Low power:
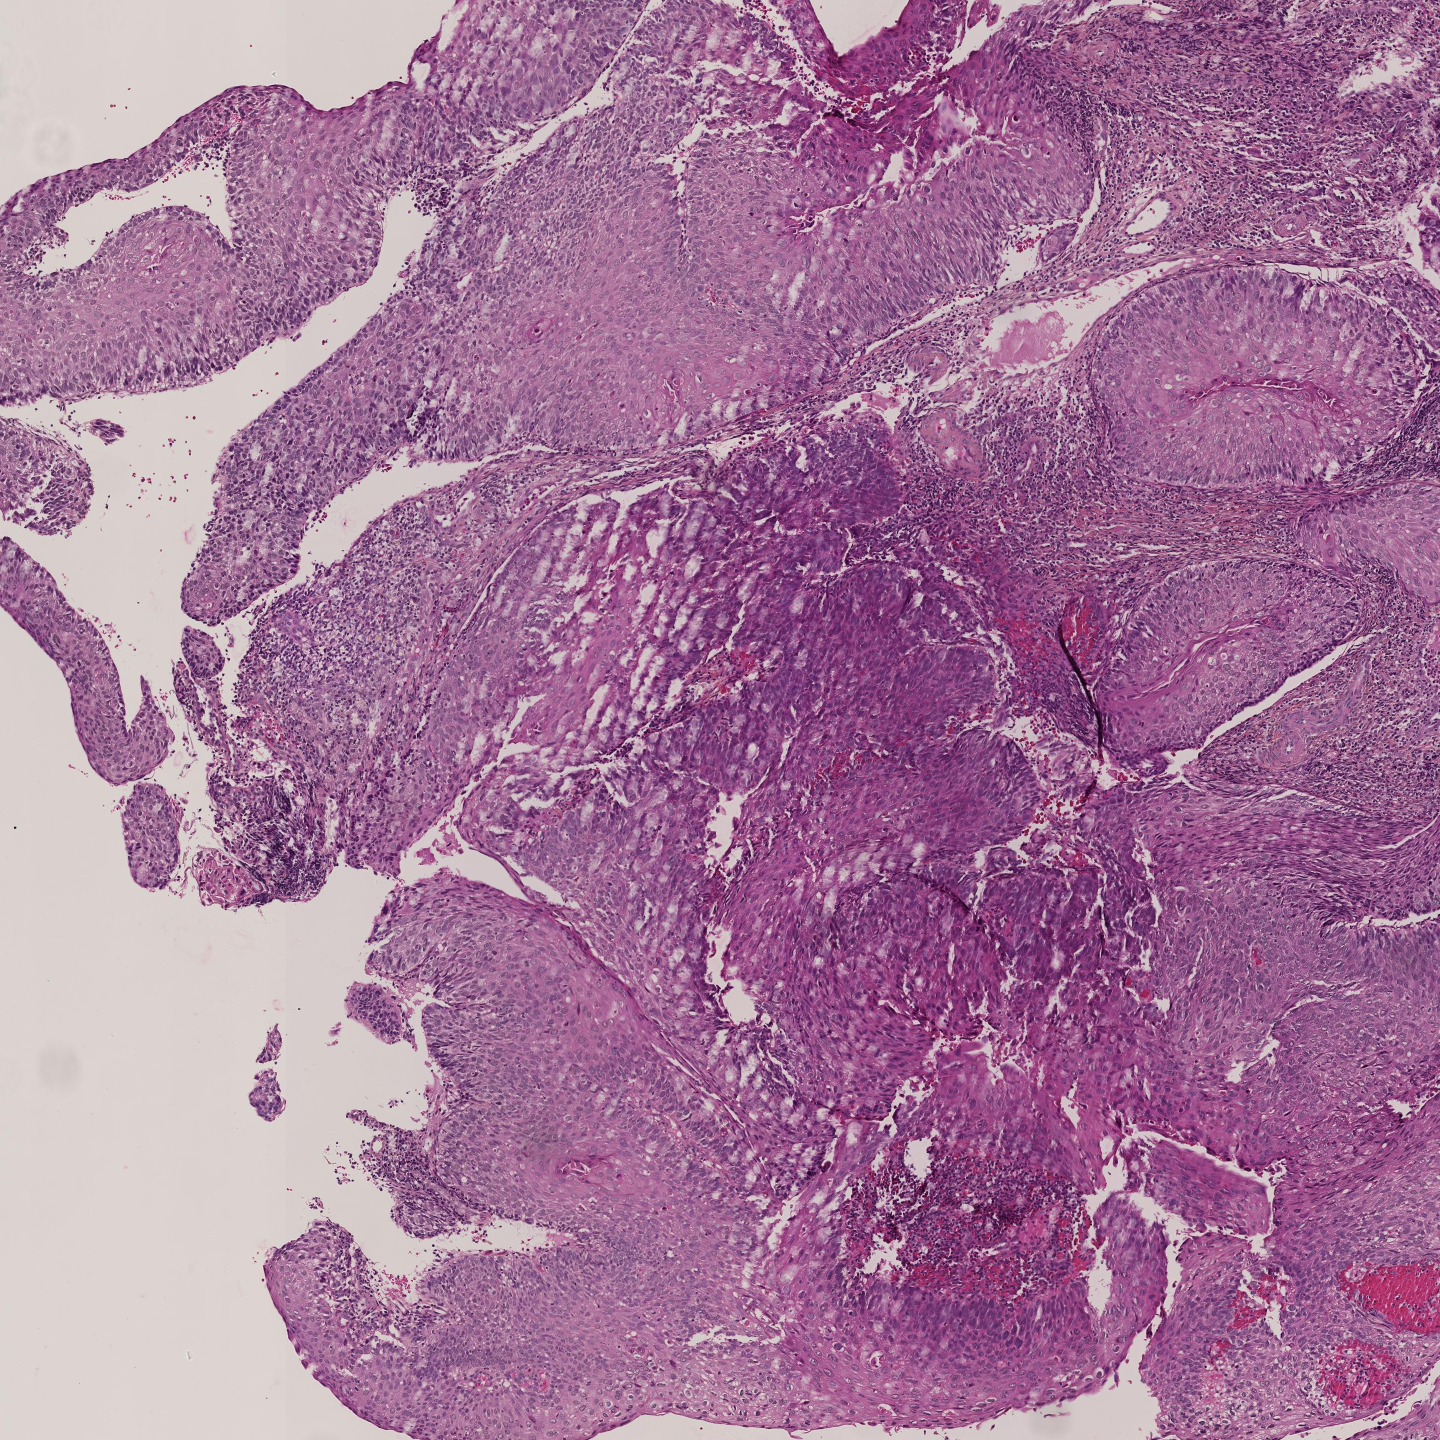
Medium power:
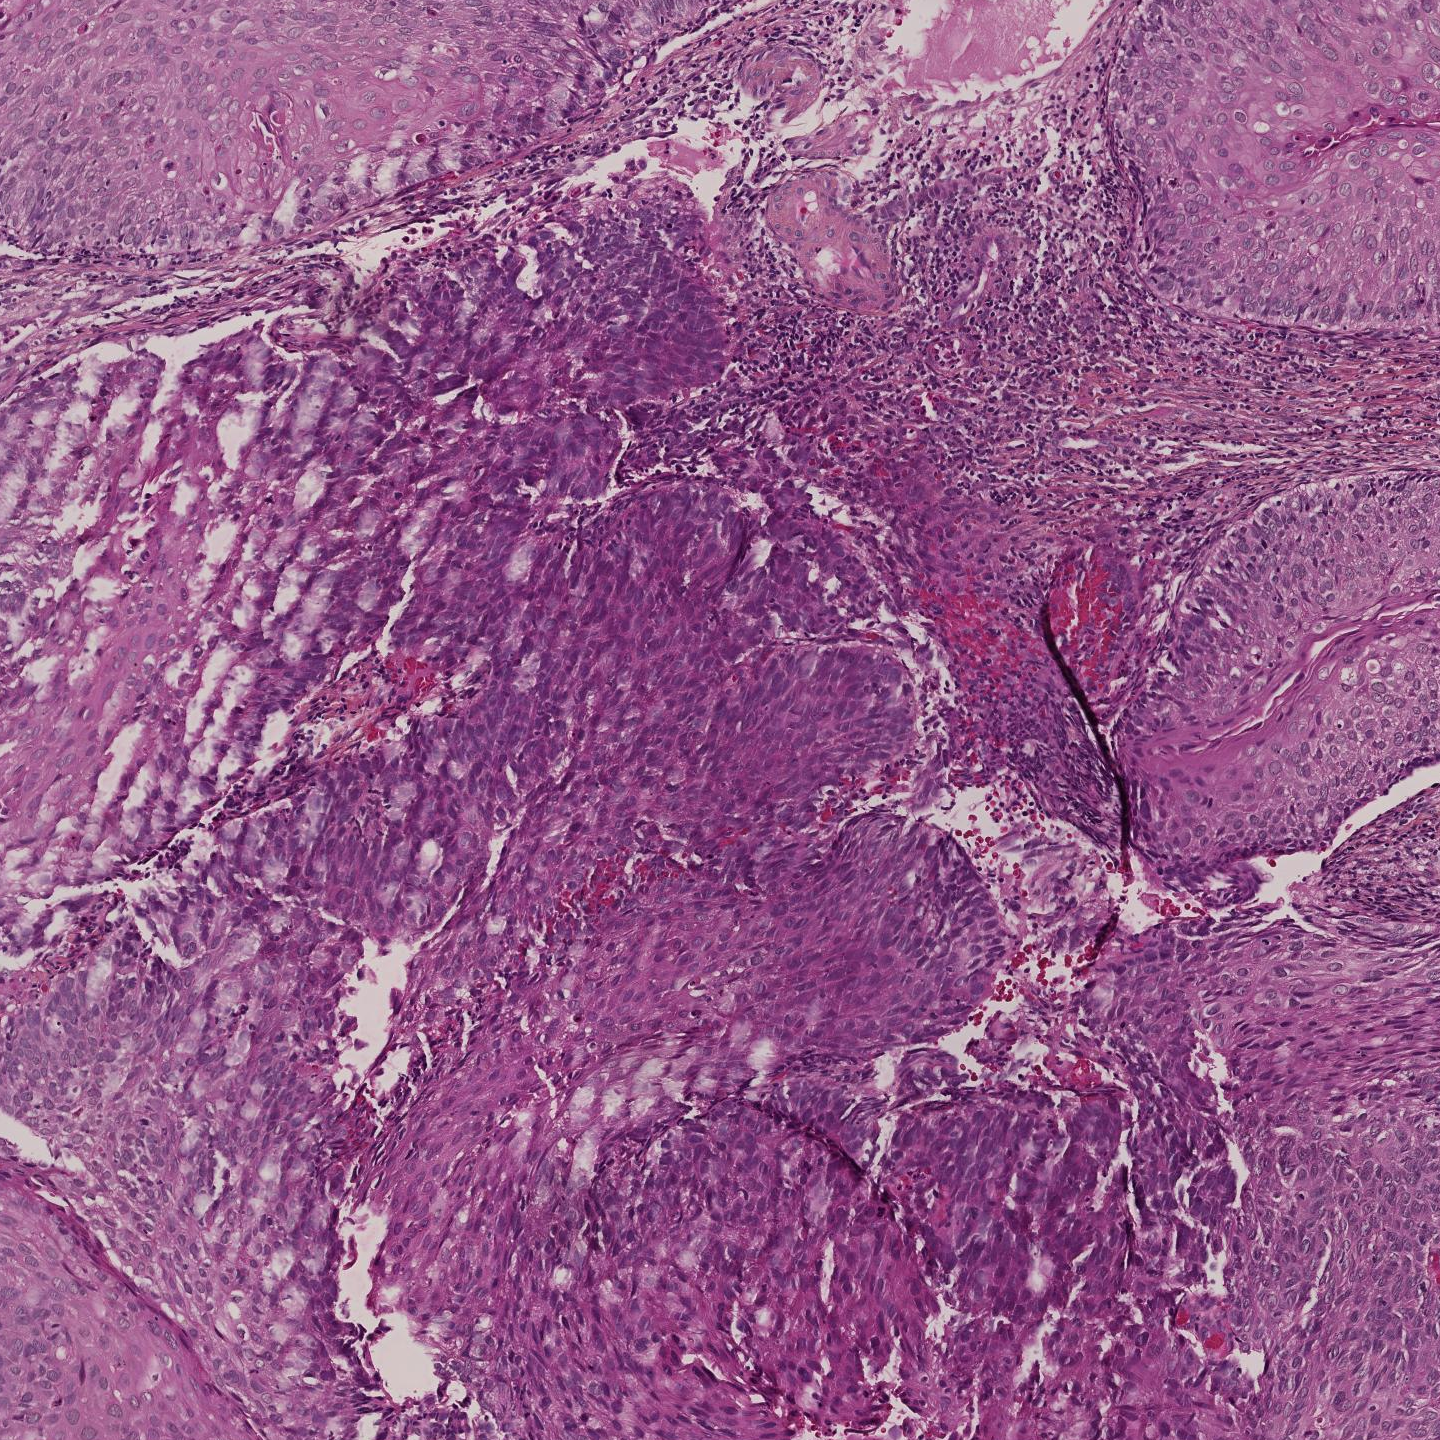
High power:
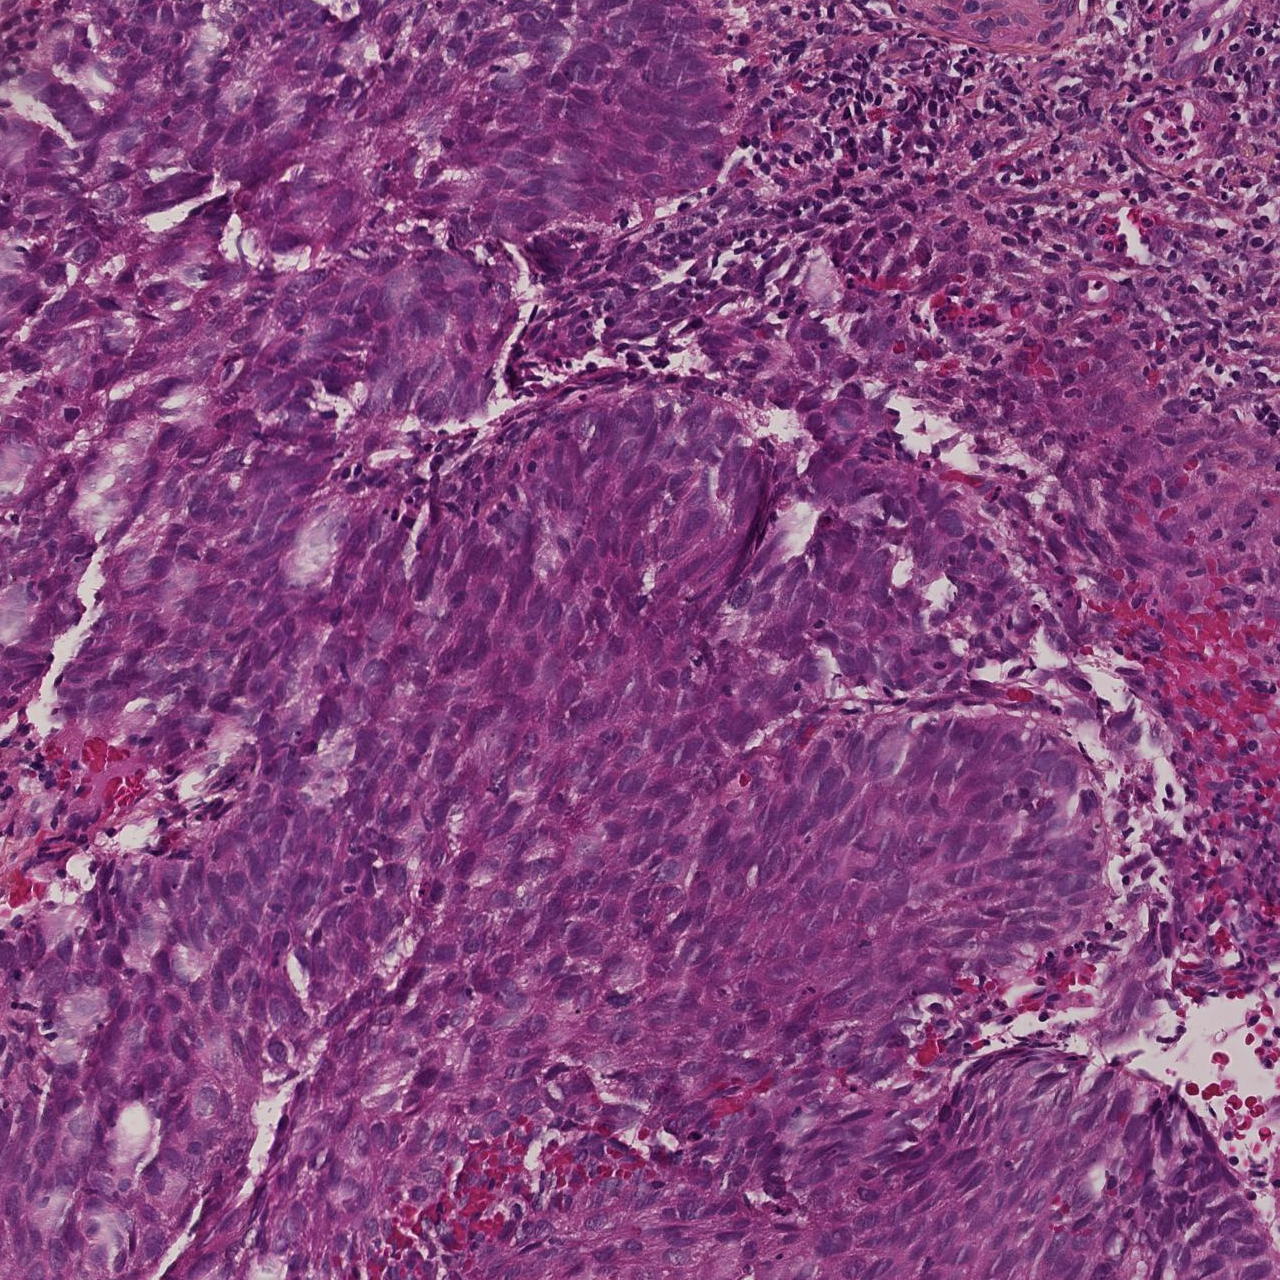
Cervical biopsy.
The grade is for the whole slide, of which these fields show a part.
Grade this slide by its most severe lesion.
Invasive cancer (squamous carcinoma).